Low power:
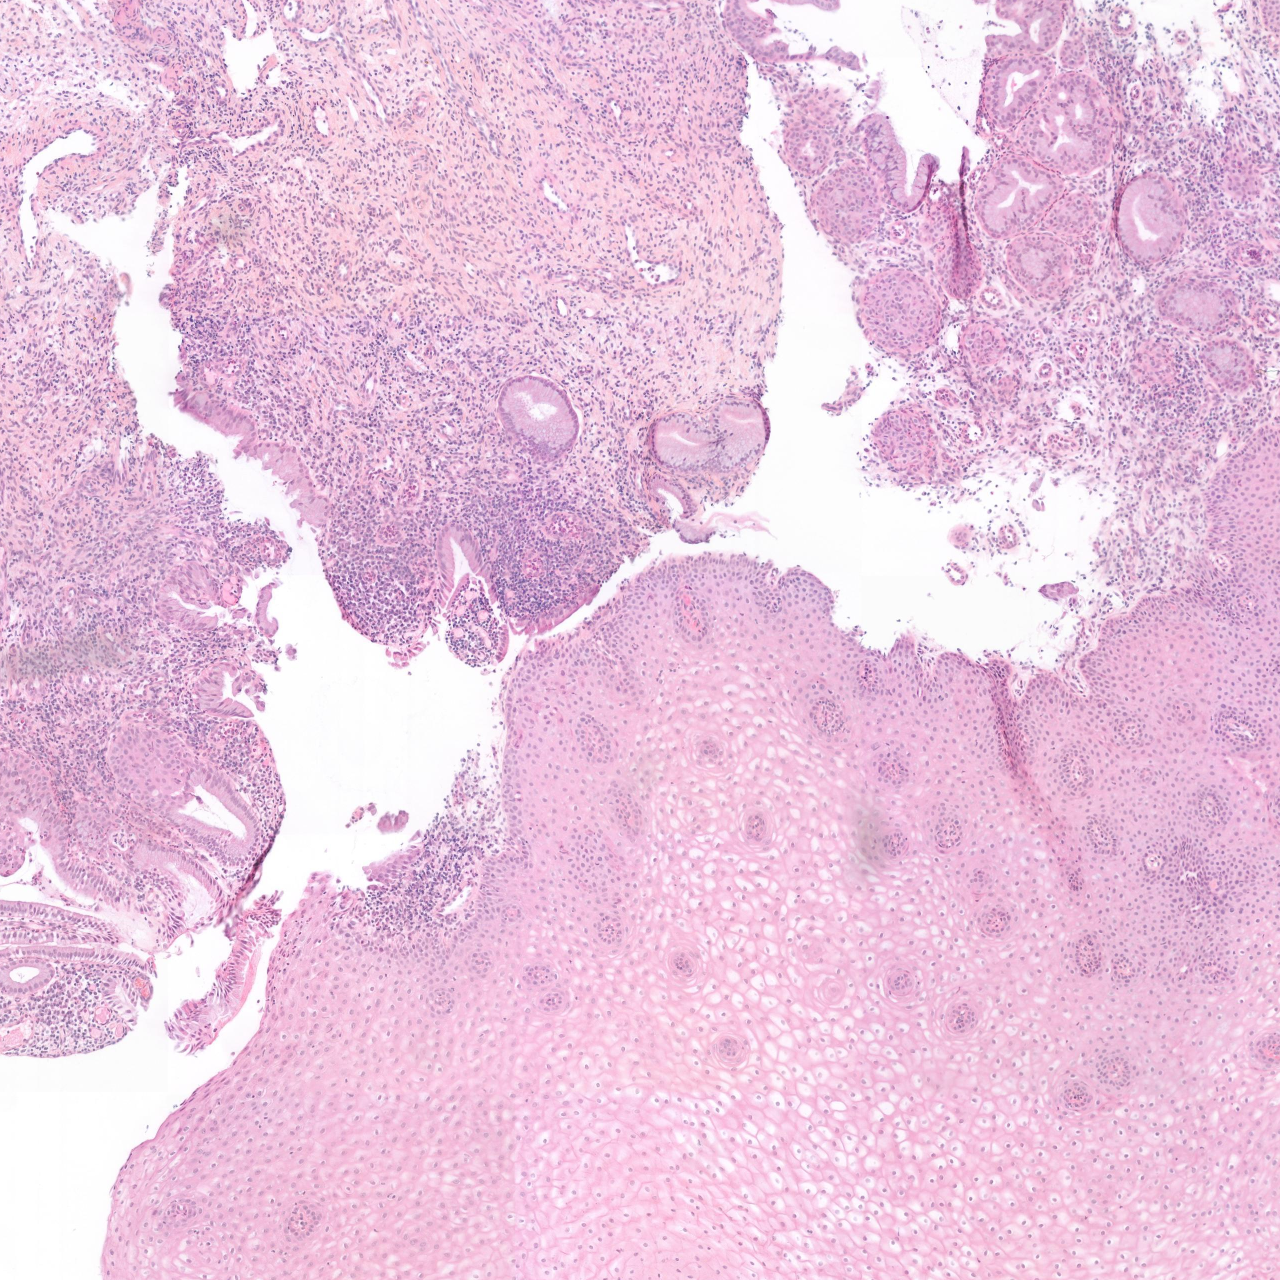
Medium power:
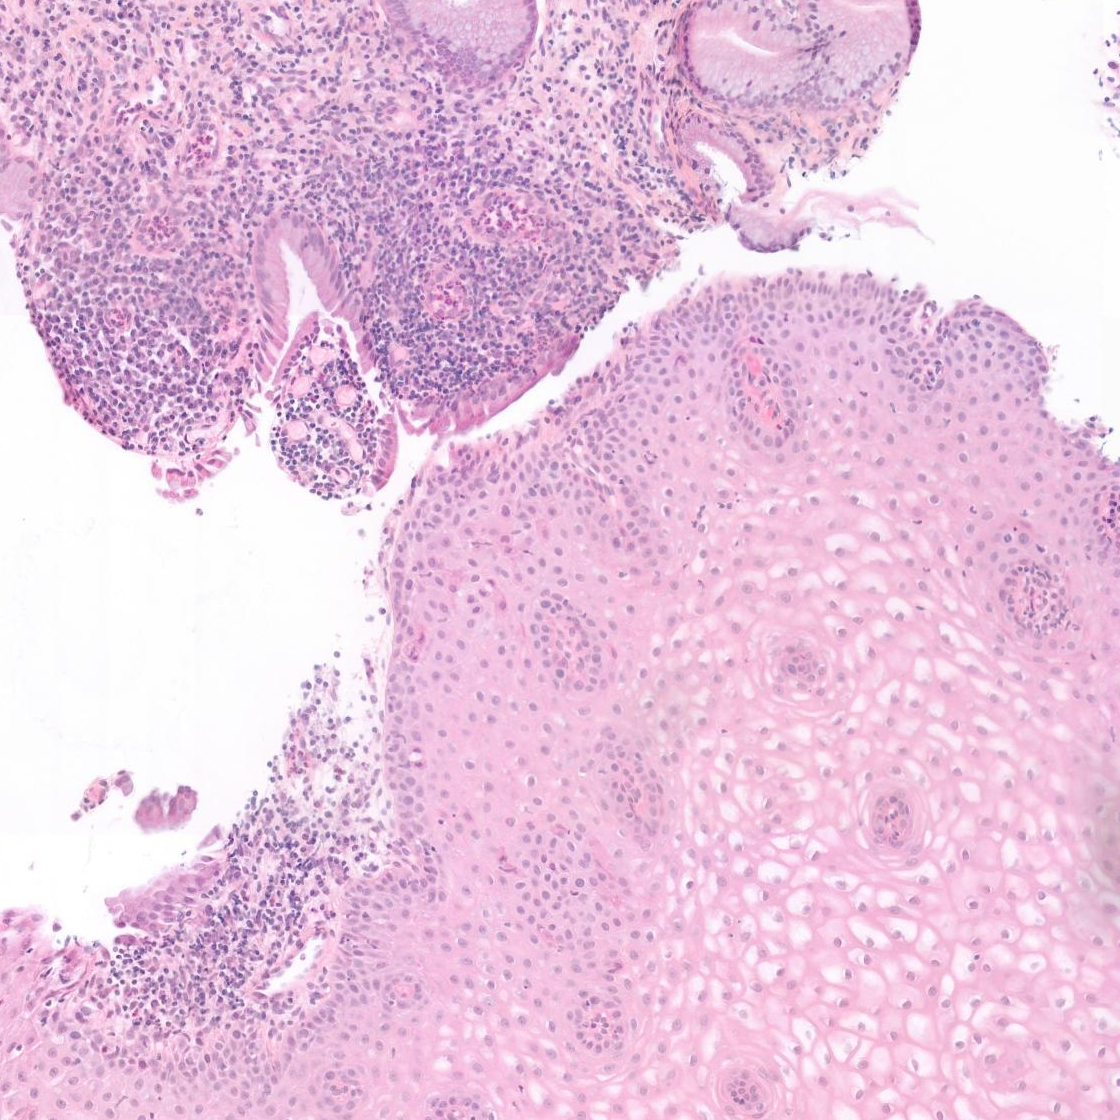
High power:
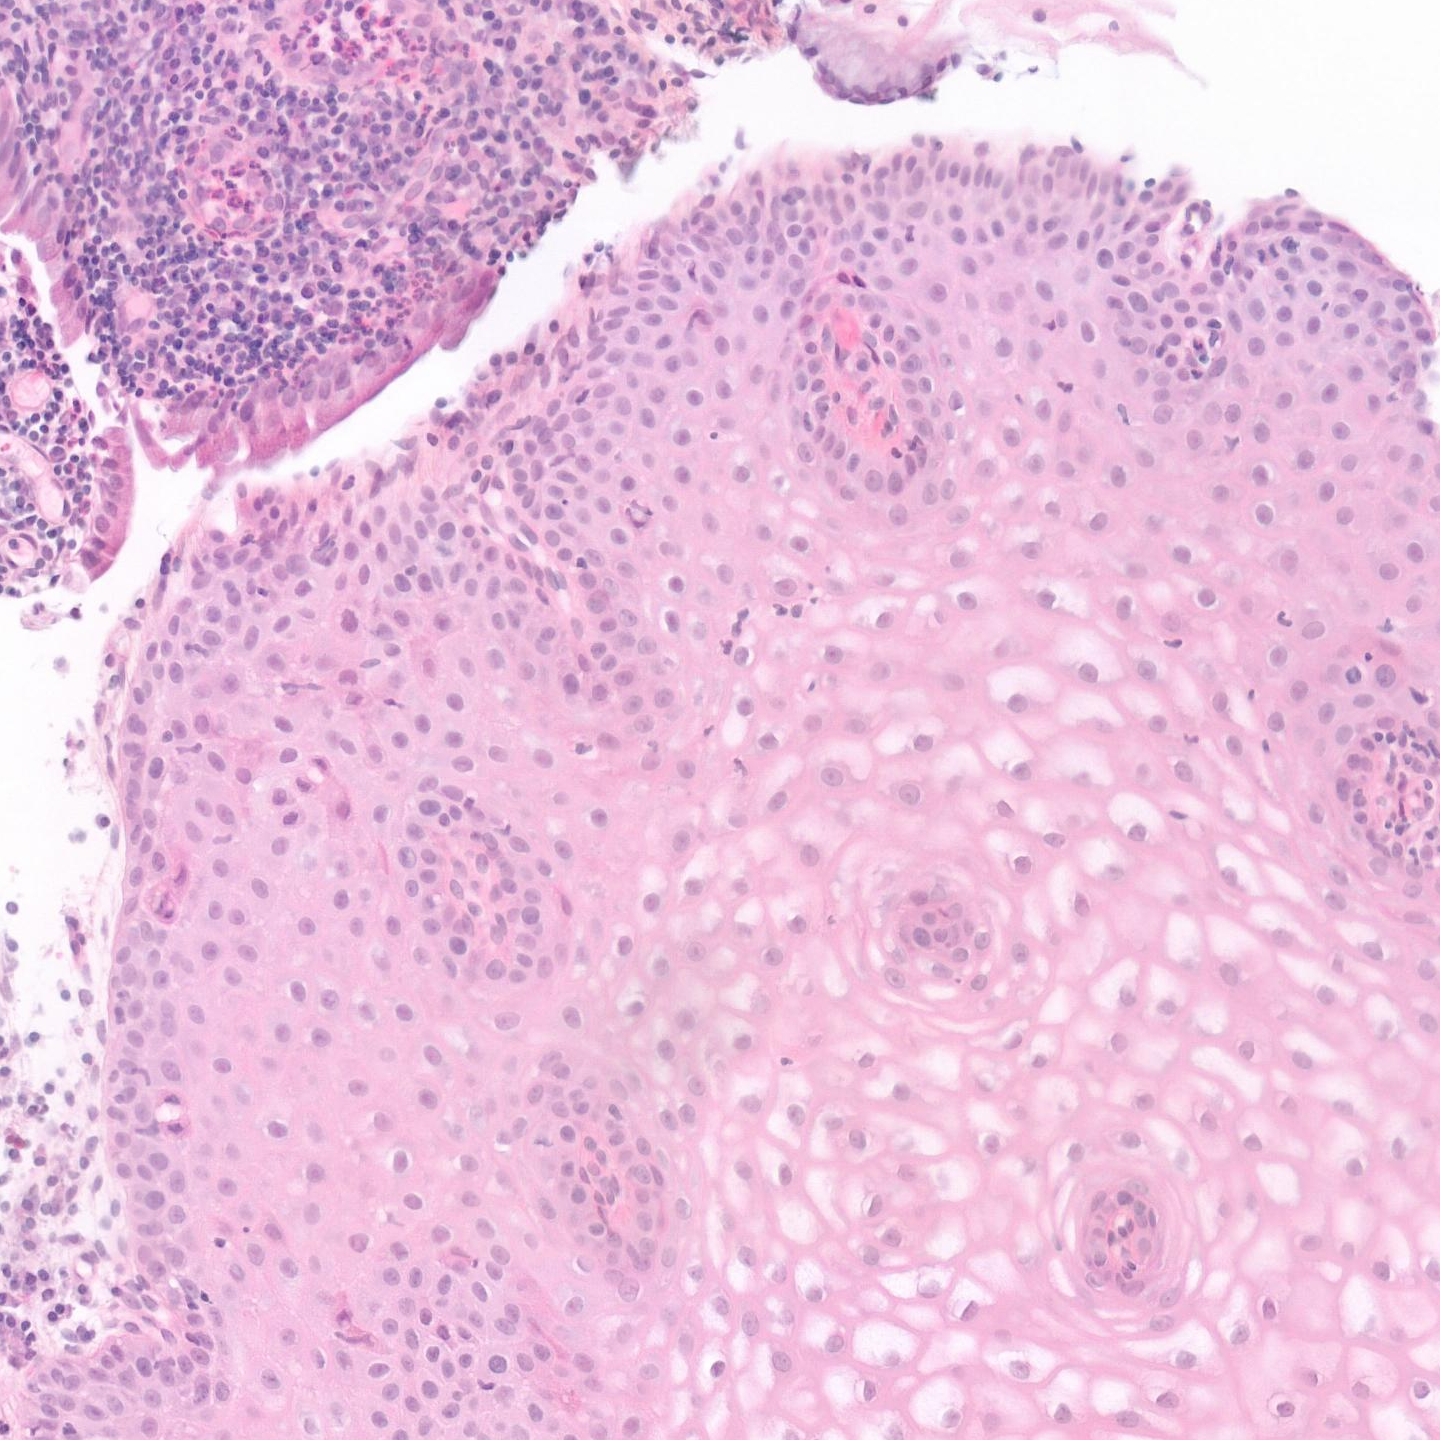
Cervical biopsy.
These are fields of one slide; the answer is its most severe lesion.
Most severe finding on the slide: benign.